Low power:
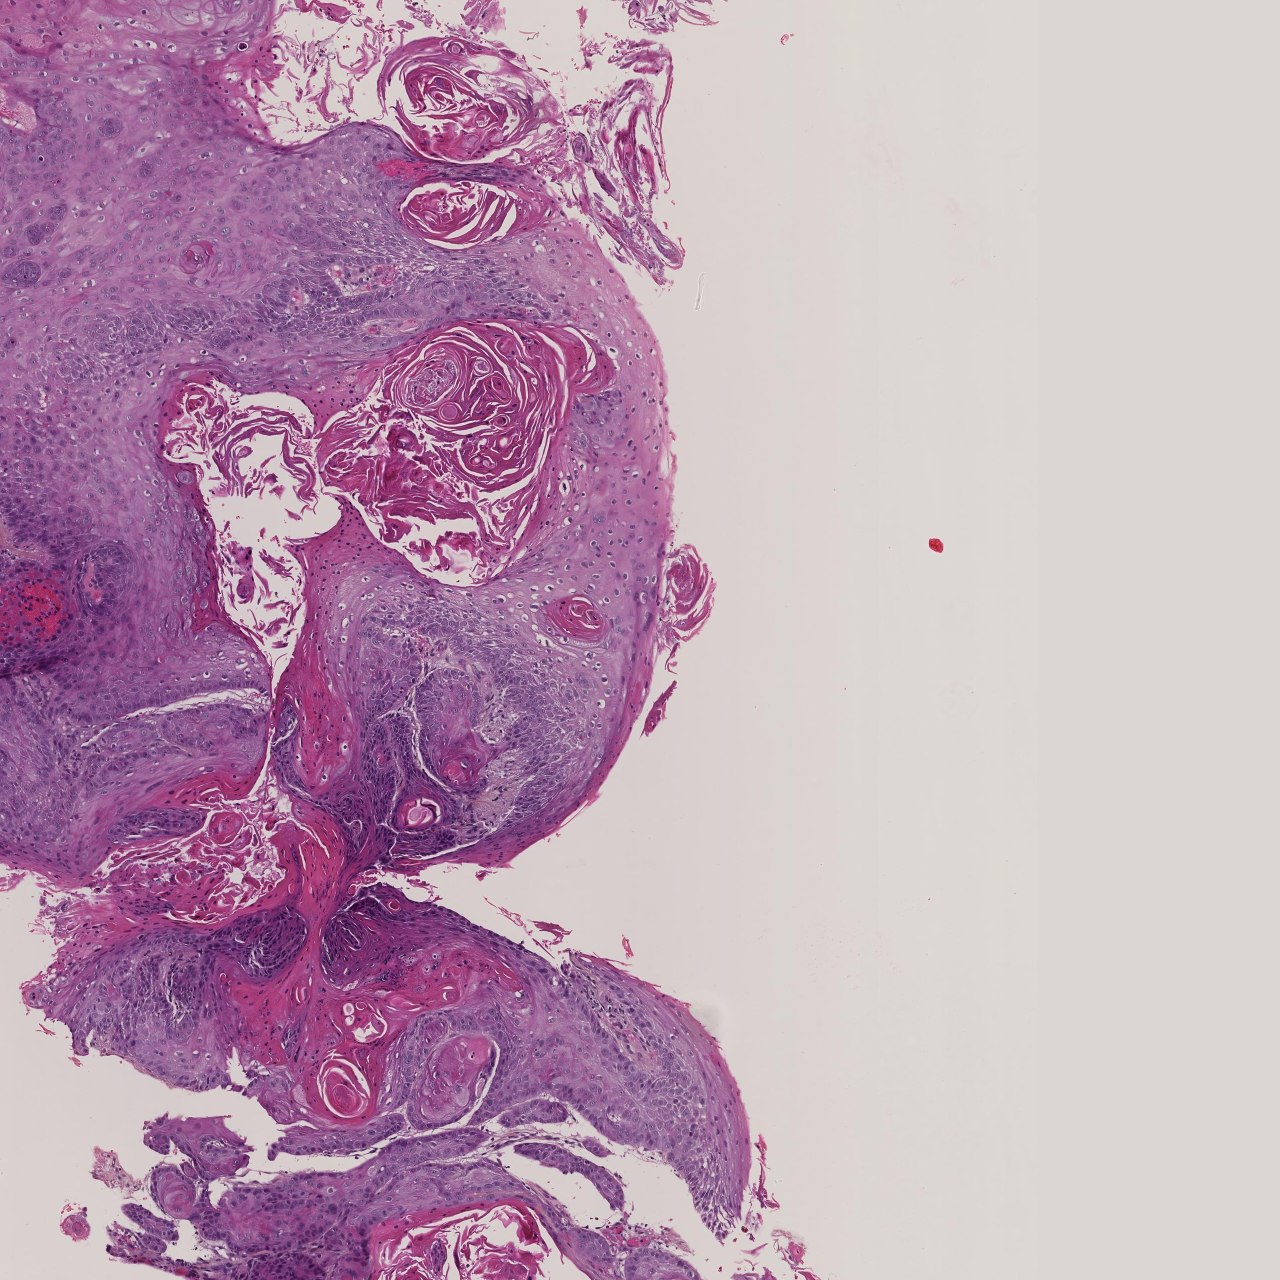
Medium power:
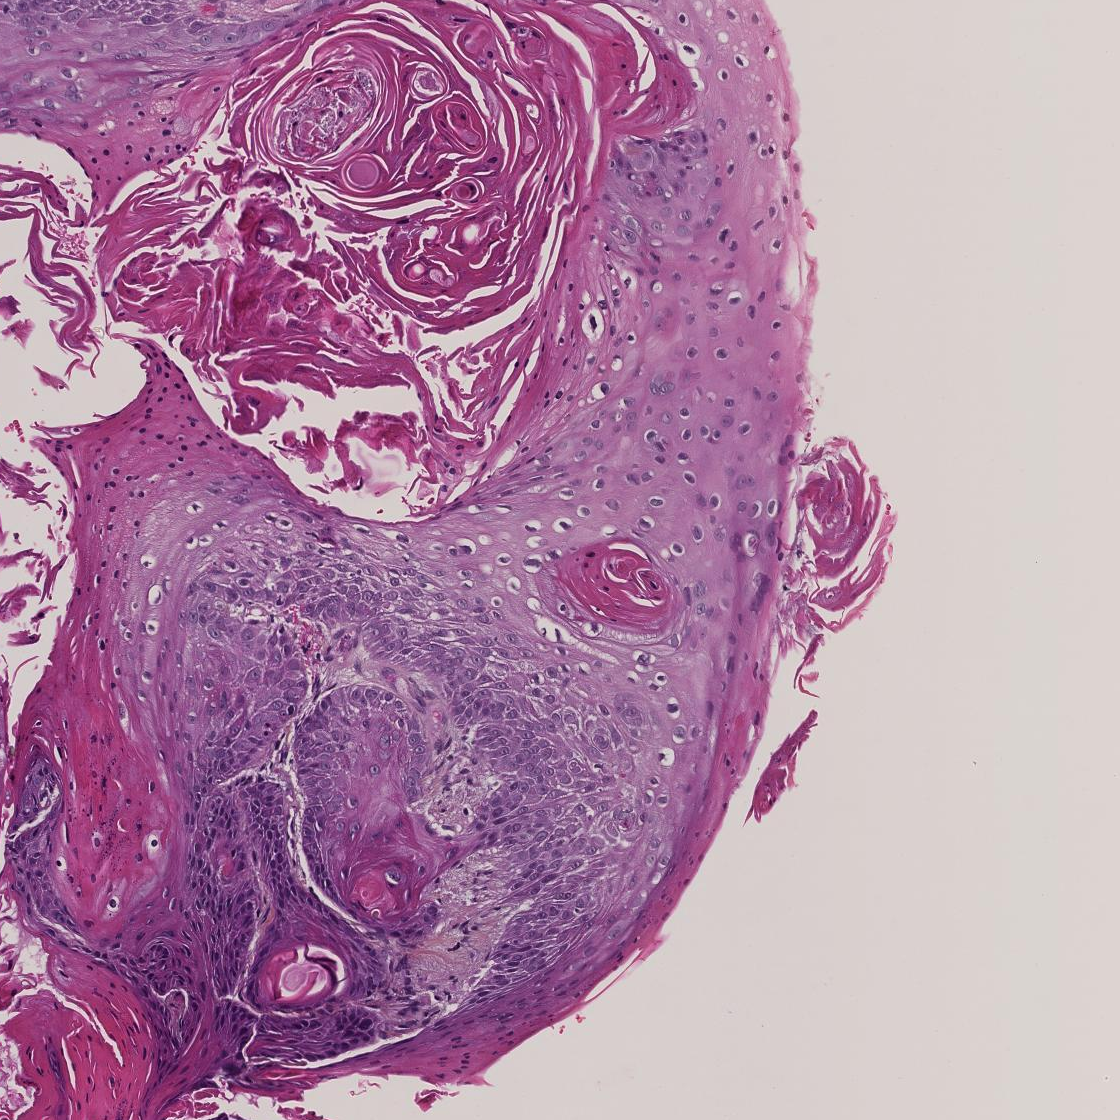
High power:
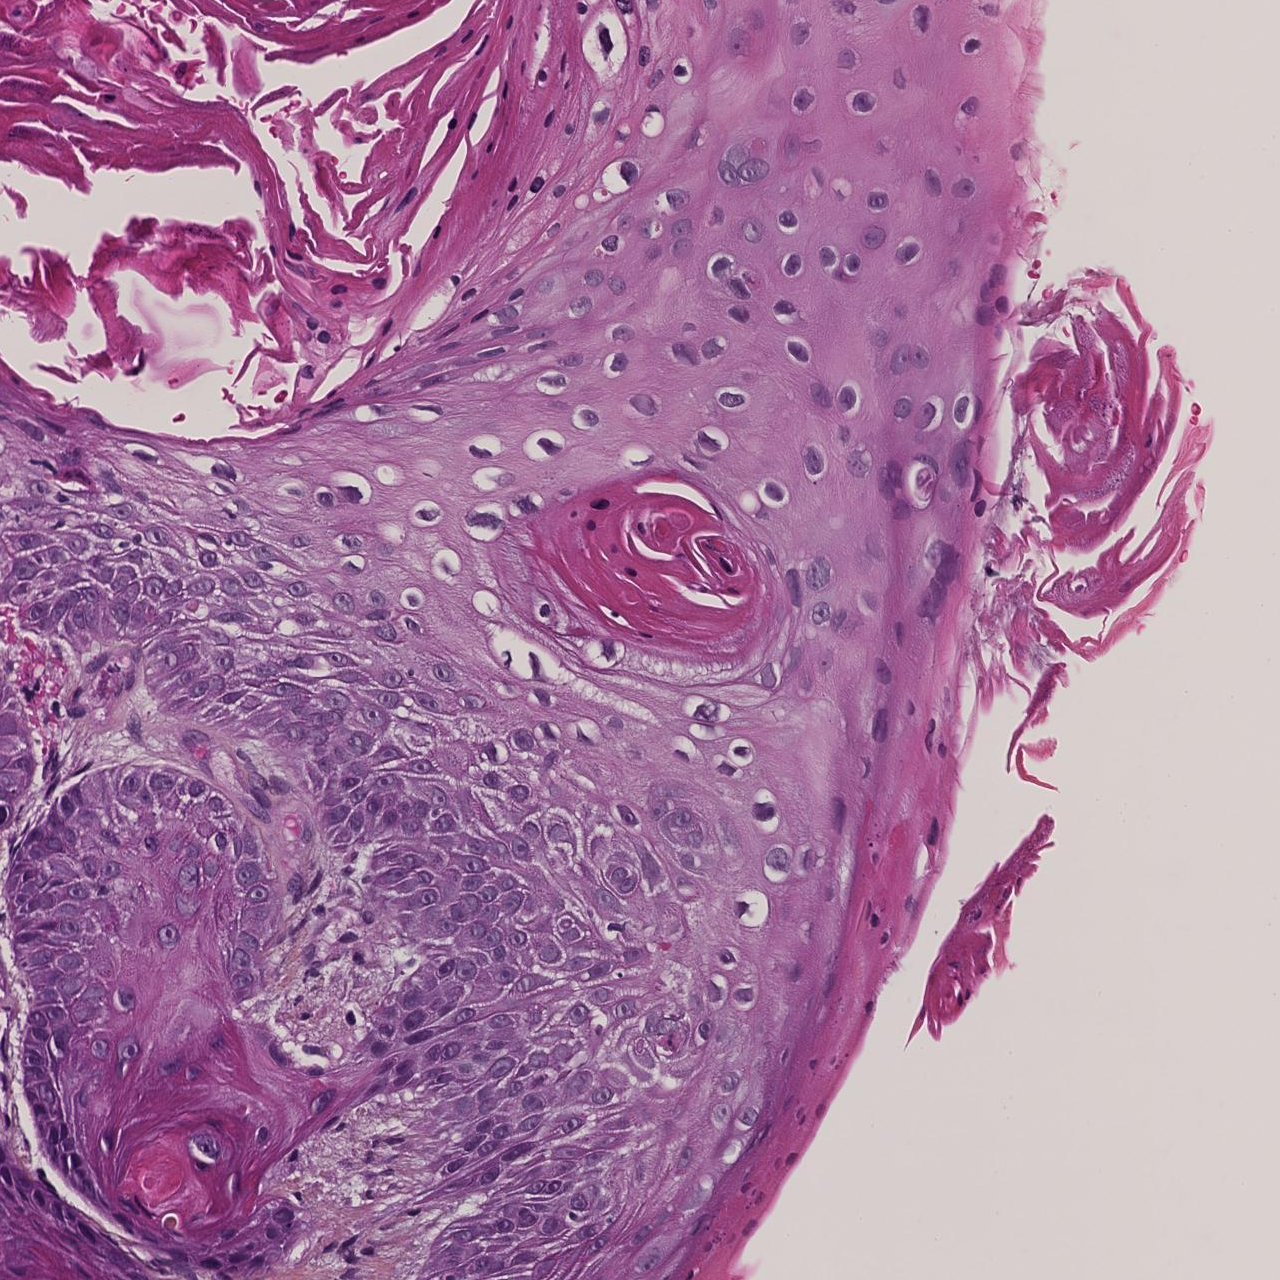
Cervical biopsy.
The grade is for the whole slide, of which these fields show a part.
Slide grade: low-grade squamous intraepithelial lesion.